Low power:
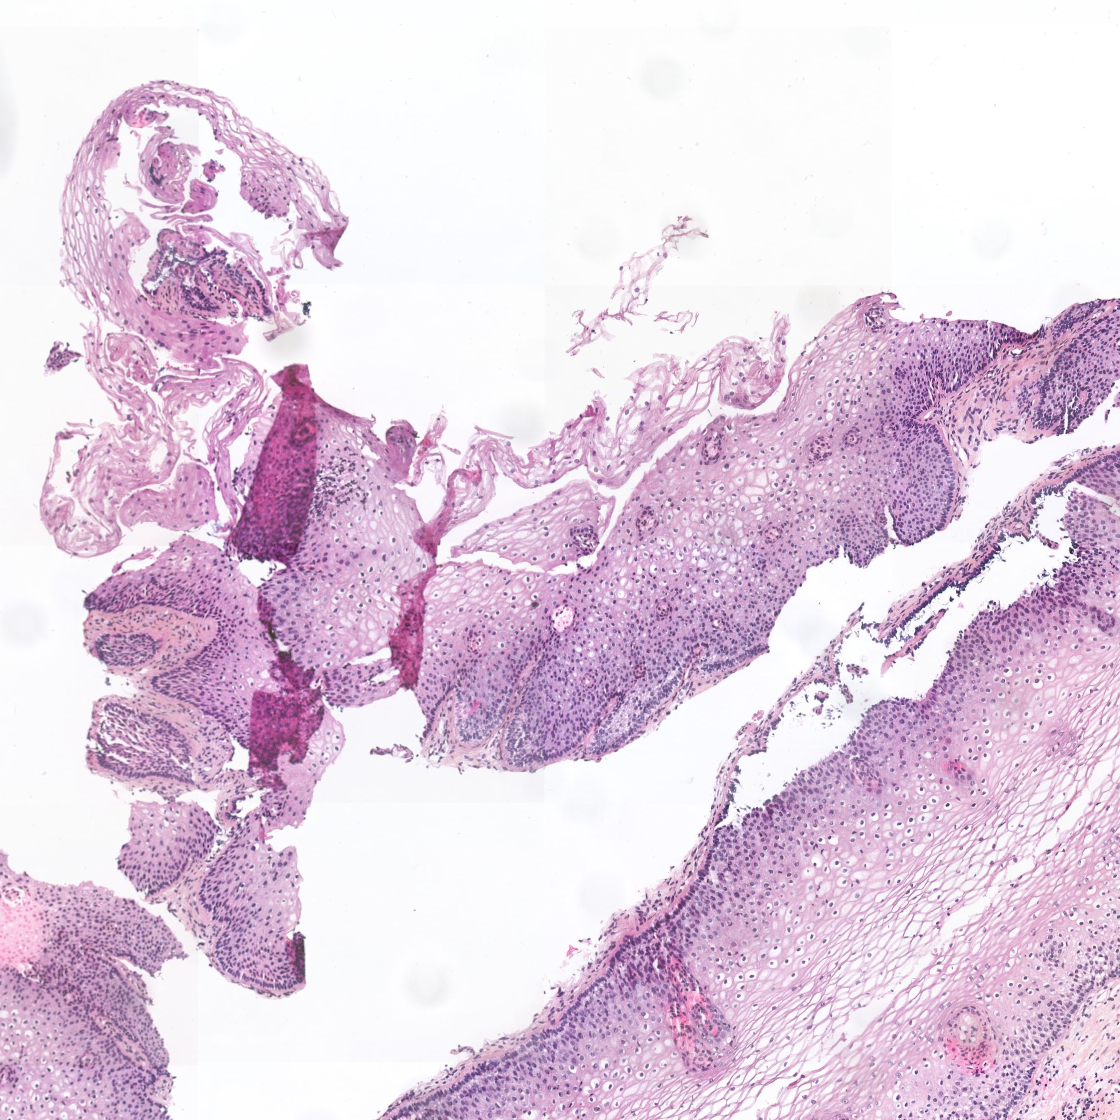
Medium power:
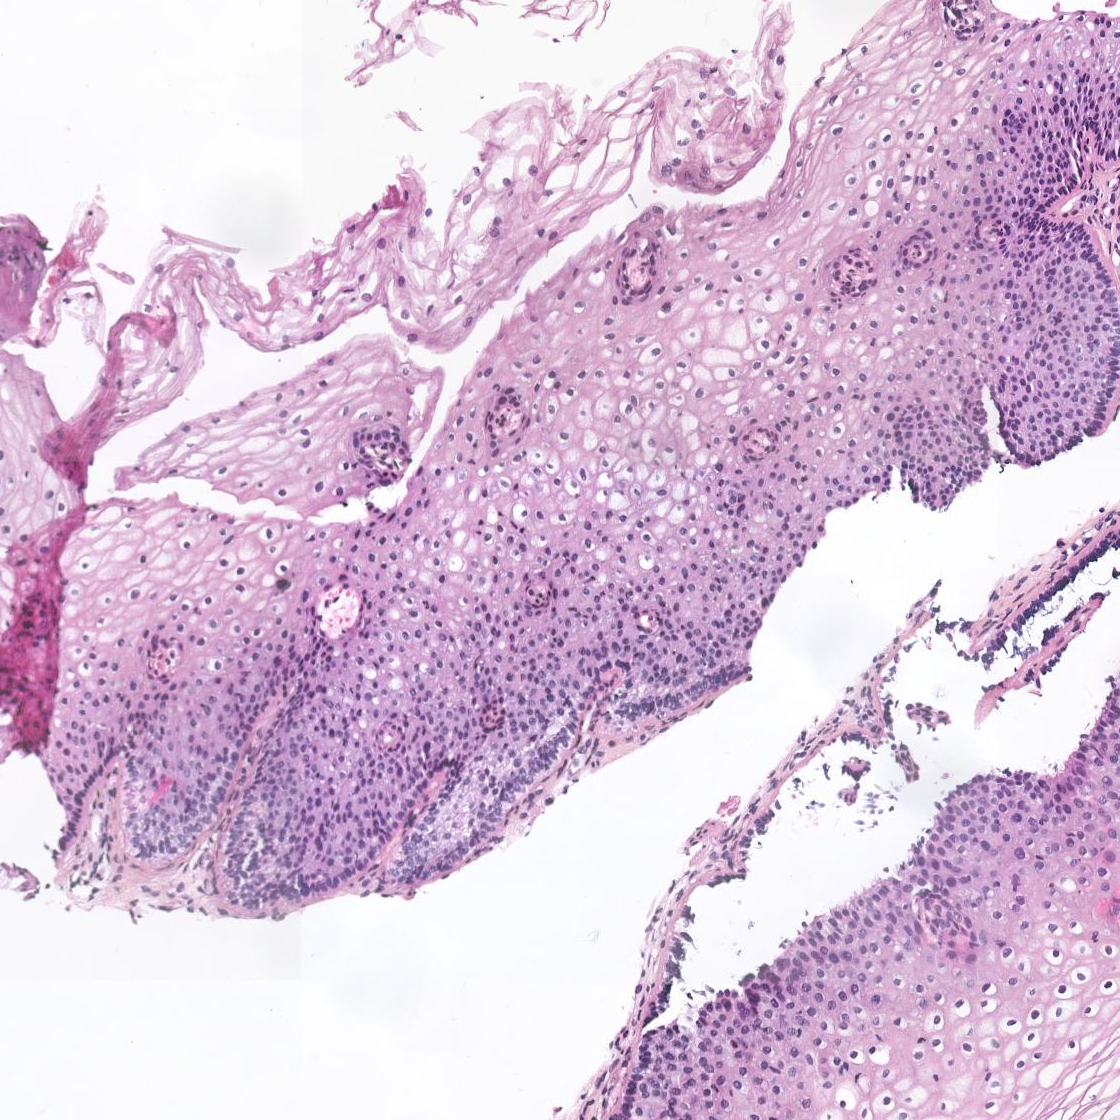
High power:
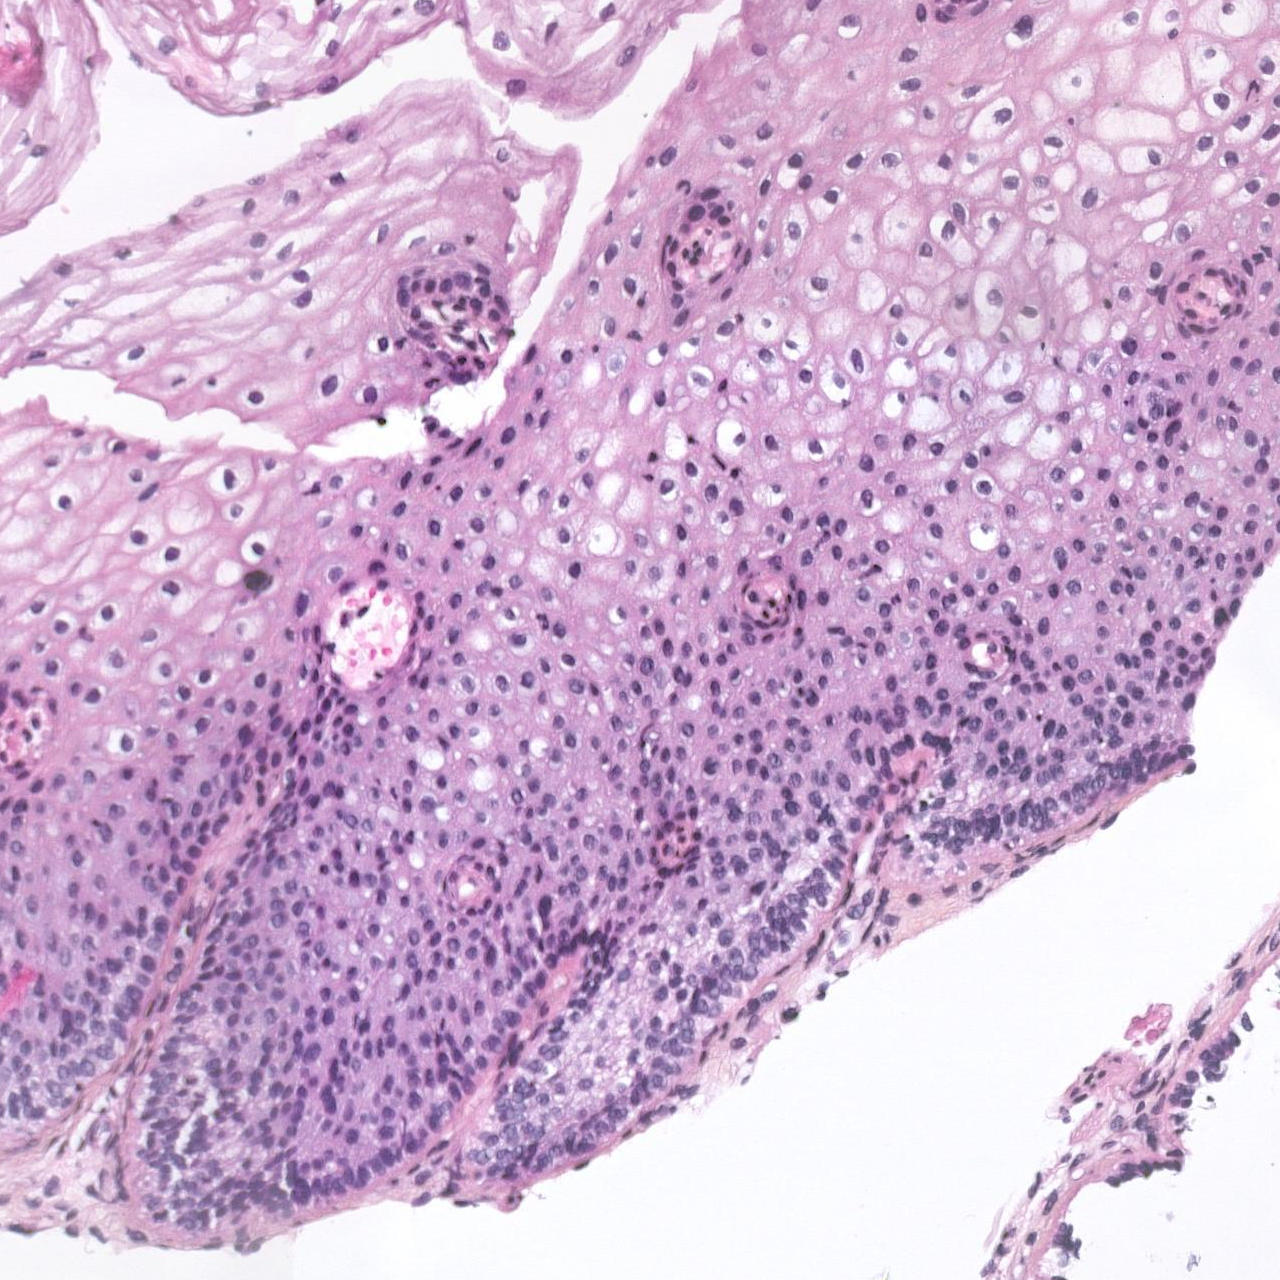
Biopsy of the uterine cervix.
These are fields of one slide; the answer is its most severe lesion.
Slide grade: benign.